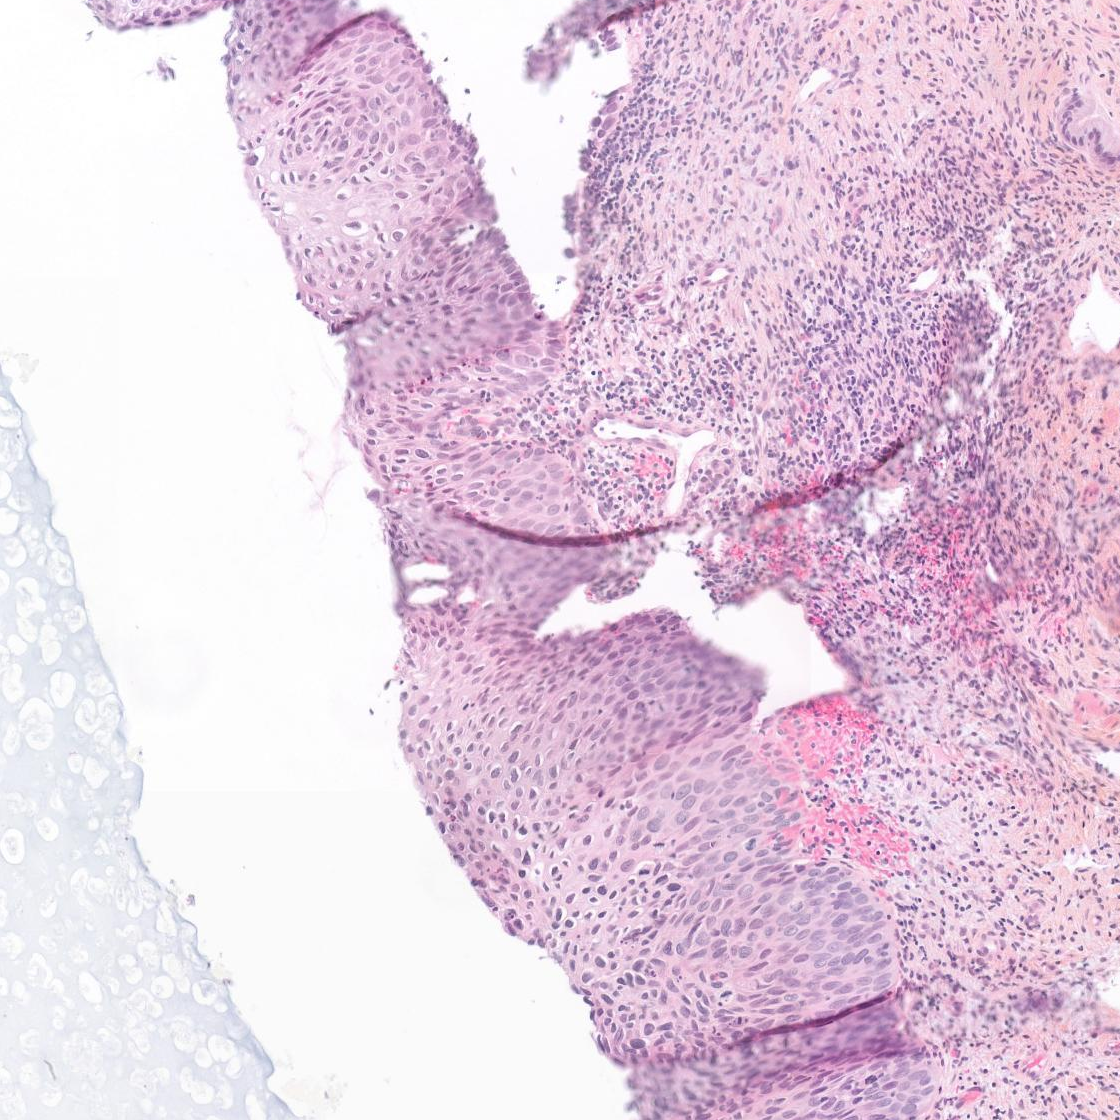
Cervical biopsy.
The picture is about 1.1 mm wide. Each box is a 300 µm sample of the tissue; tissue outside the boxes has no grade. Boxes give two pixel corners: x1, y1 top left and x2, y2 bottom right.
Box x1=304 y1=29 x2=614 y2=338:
High-grade squamous intraepithelial lesion.
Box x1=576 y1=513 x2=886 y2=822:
High-grade squamous intraepithelial lesion.
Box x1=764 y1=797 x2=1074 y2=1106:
High-grade squamous intraepithelial lesion.